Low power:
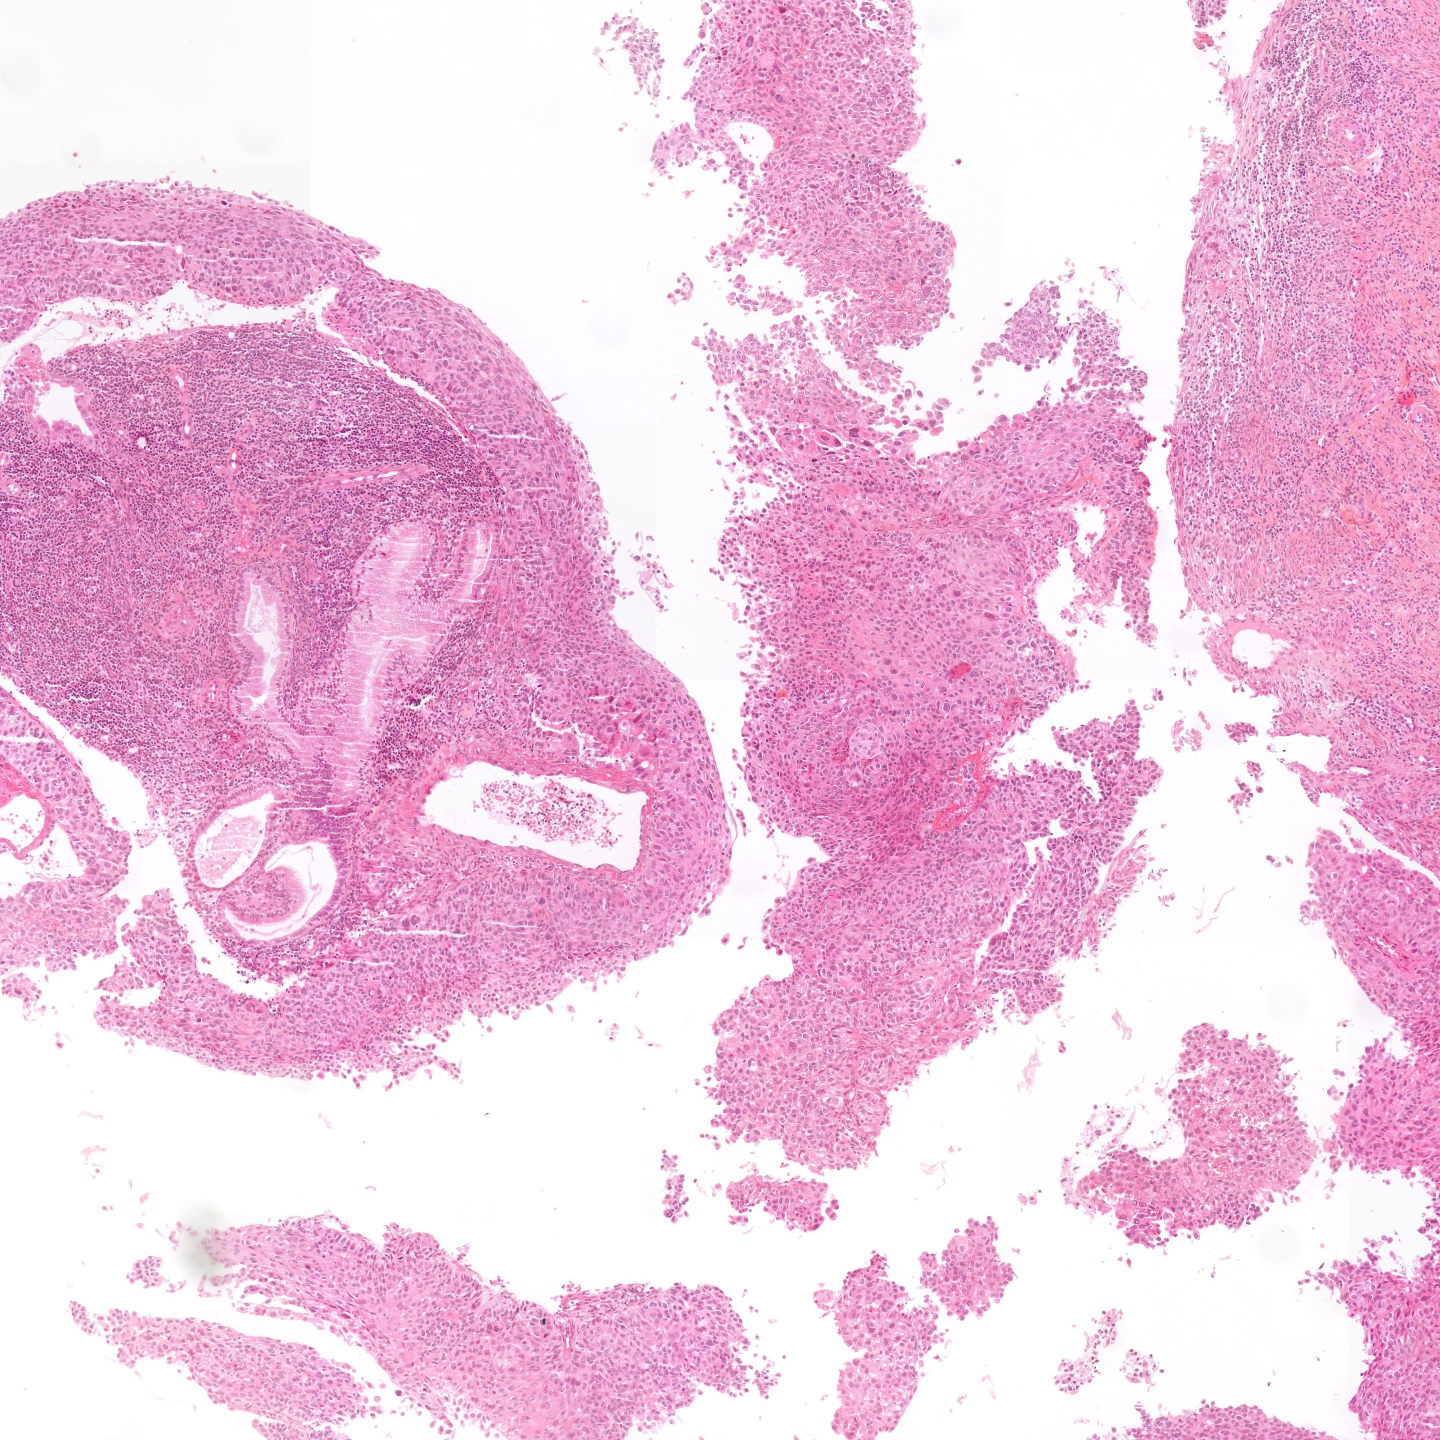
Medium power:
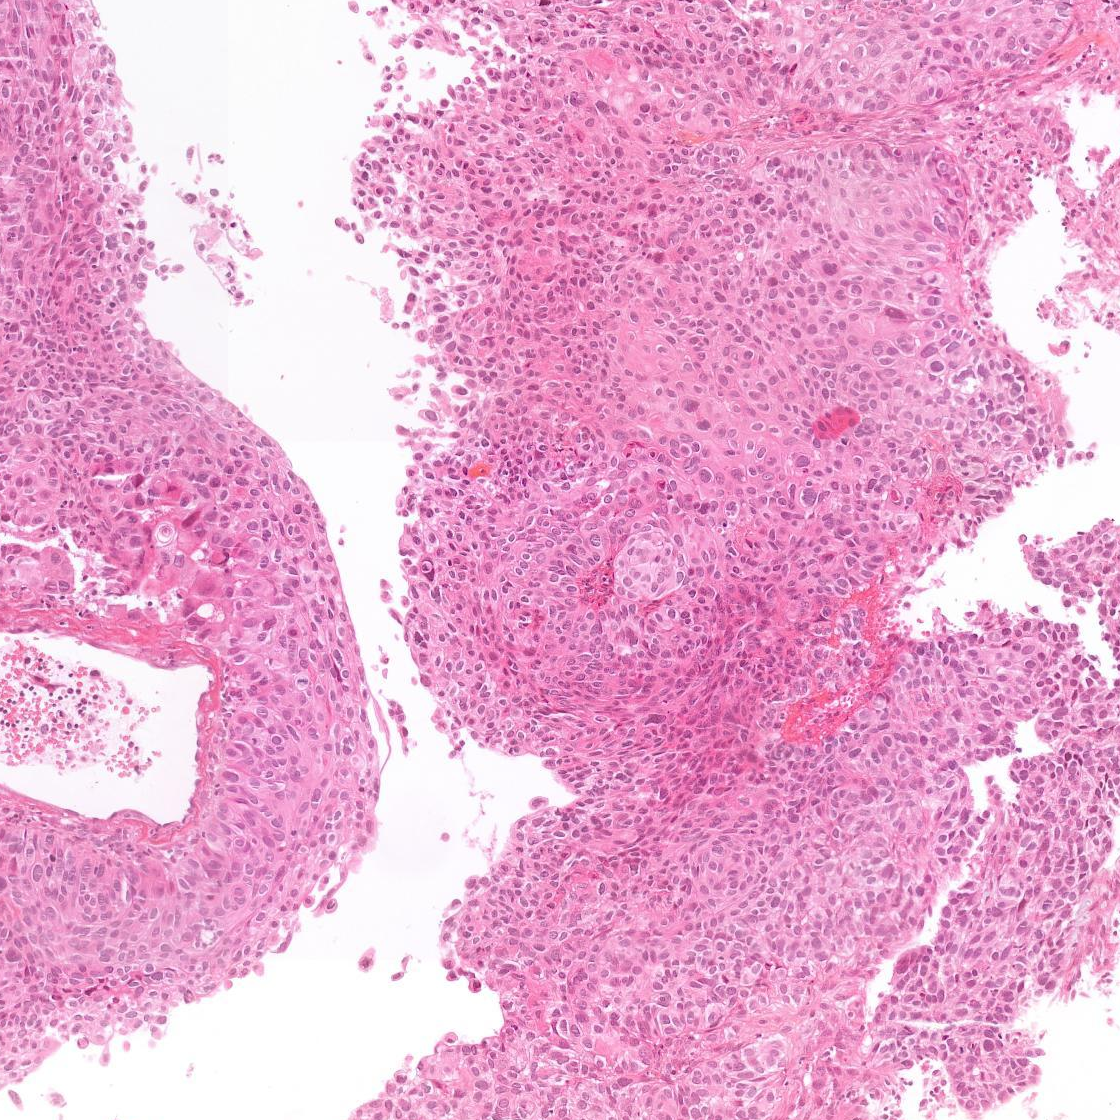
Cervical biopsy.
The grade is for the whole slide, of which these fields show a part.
Most severe finding on the slide: invasive cancer (squamous carcinoma).